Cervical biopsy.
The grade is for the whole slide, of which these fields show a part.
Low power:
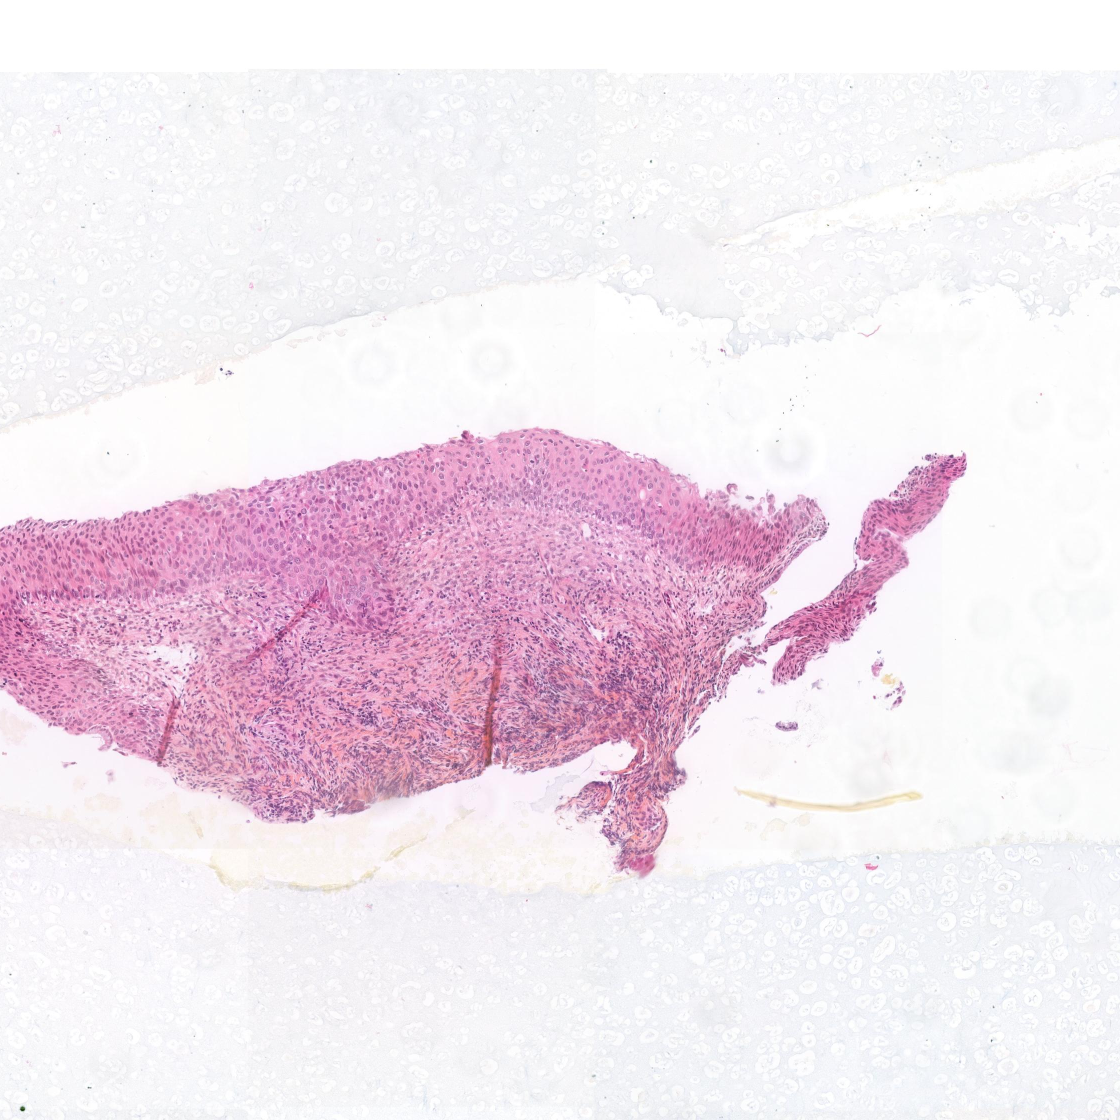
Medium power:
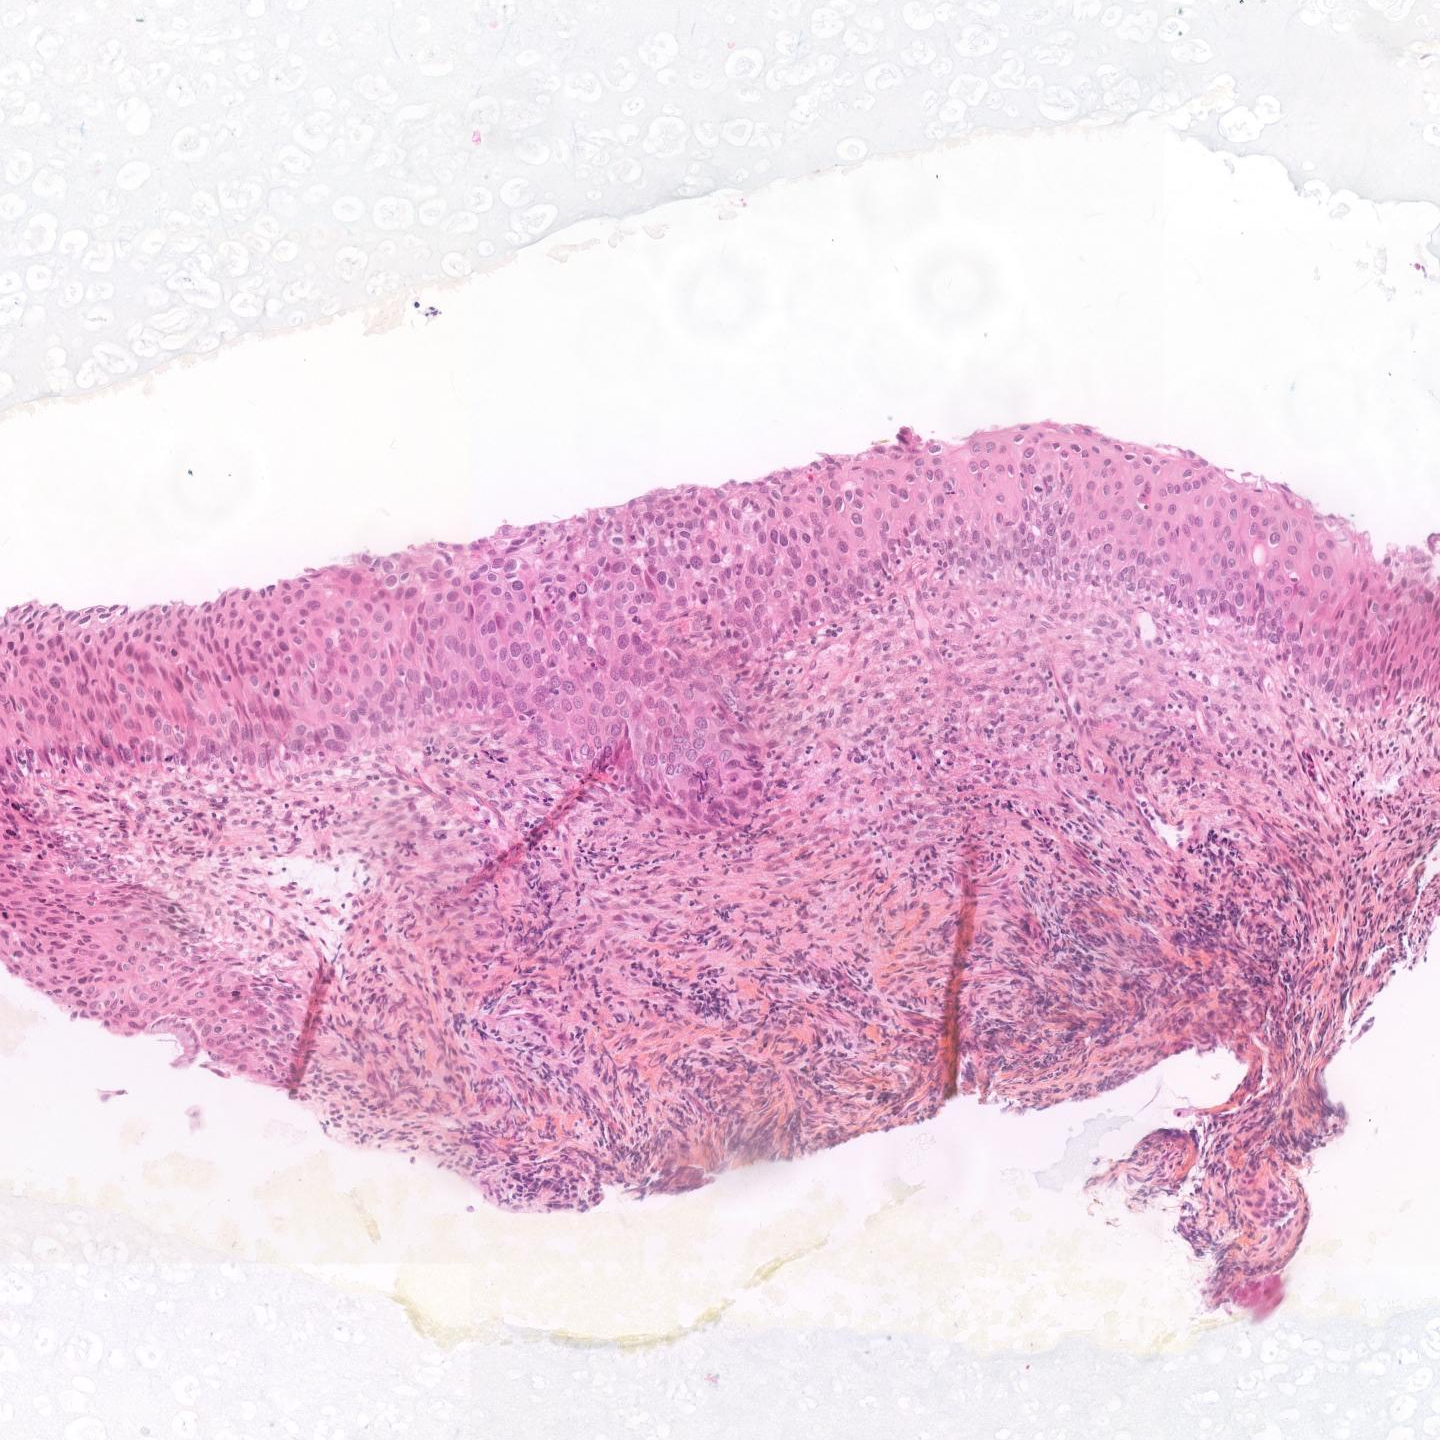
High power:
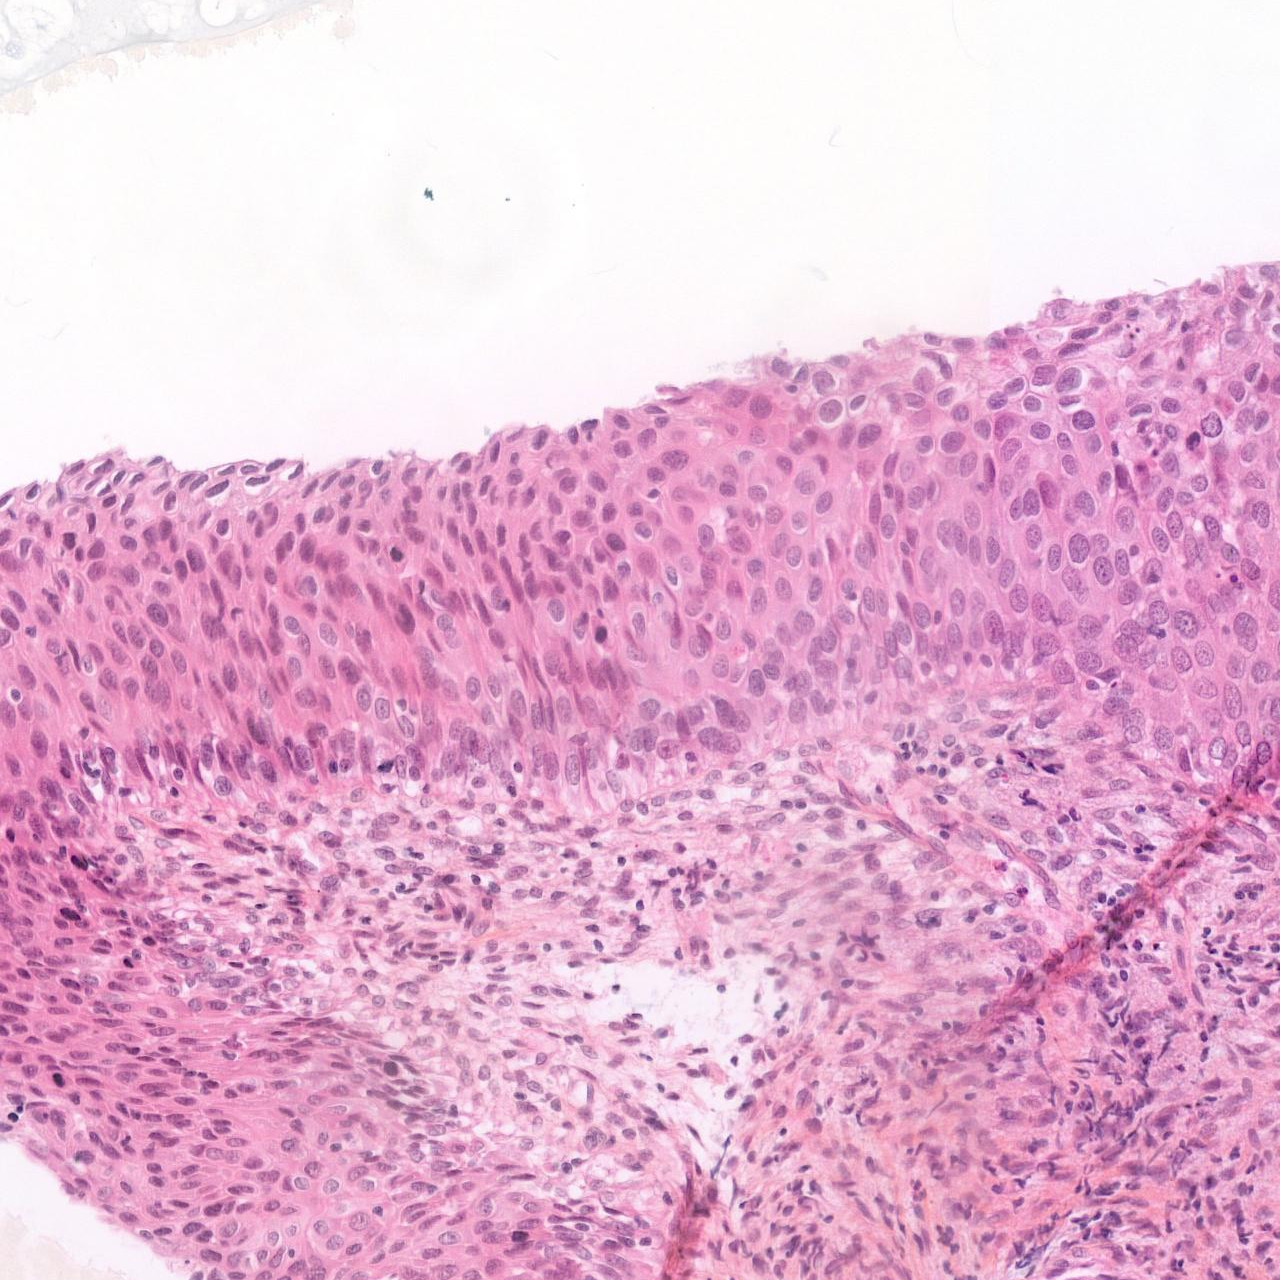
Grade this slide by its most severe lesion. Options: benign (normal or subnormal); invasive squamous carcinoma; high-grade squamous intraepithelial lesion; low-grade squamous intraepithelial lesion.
High-grade squamous intraepithelial lesion.